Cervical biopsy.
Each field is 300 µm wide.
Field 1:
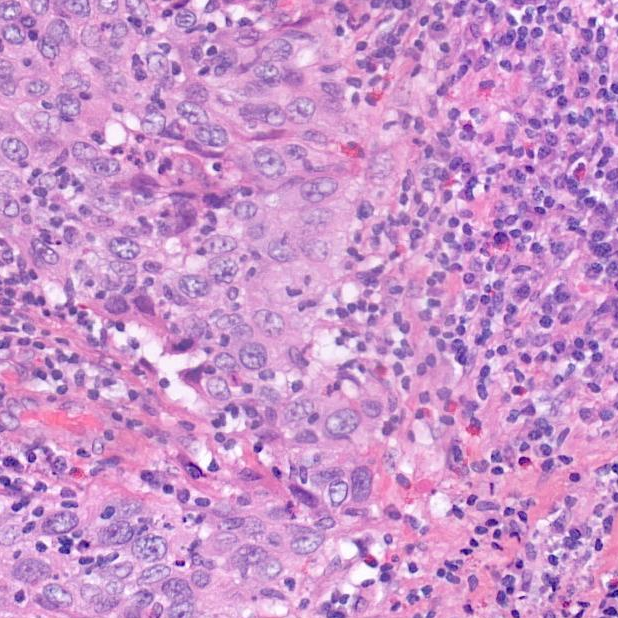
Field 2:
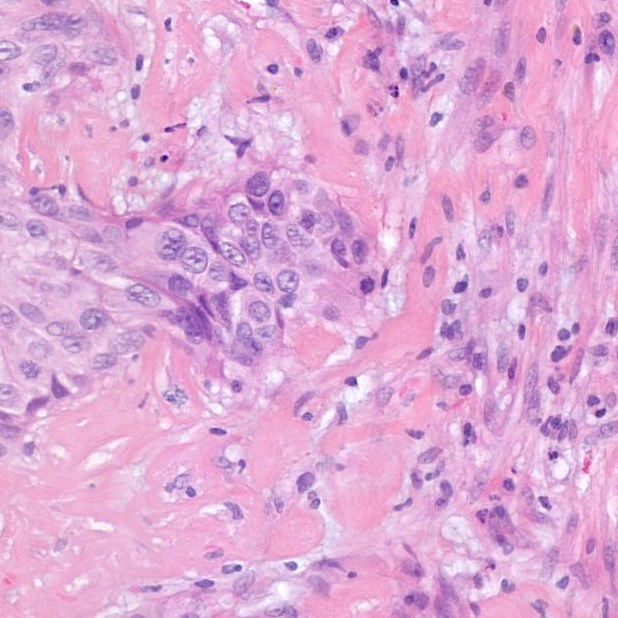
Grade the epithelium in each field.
Field 1: invasive cancer (squamous carcinoma).
Field 2: invasive cancer (squamous carcinoma).